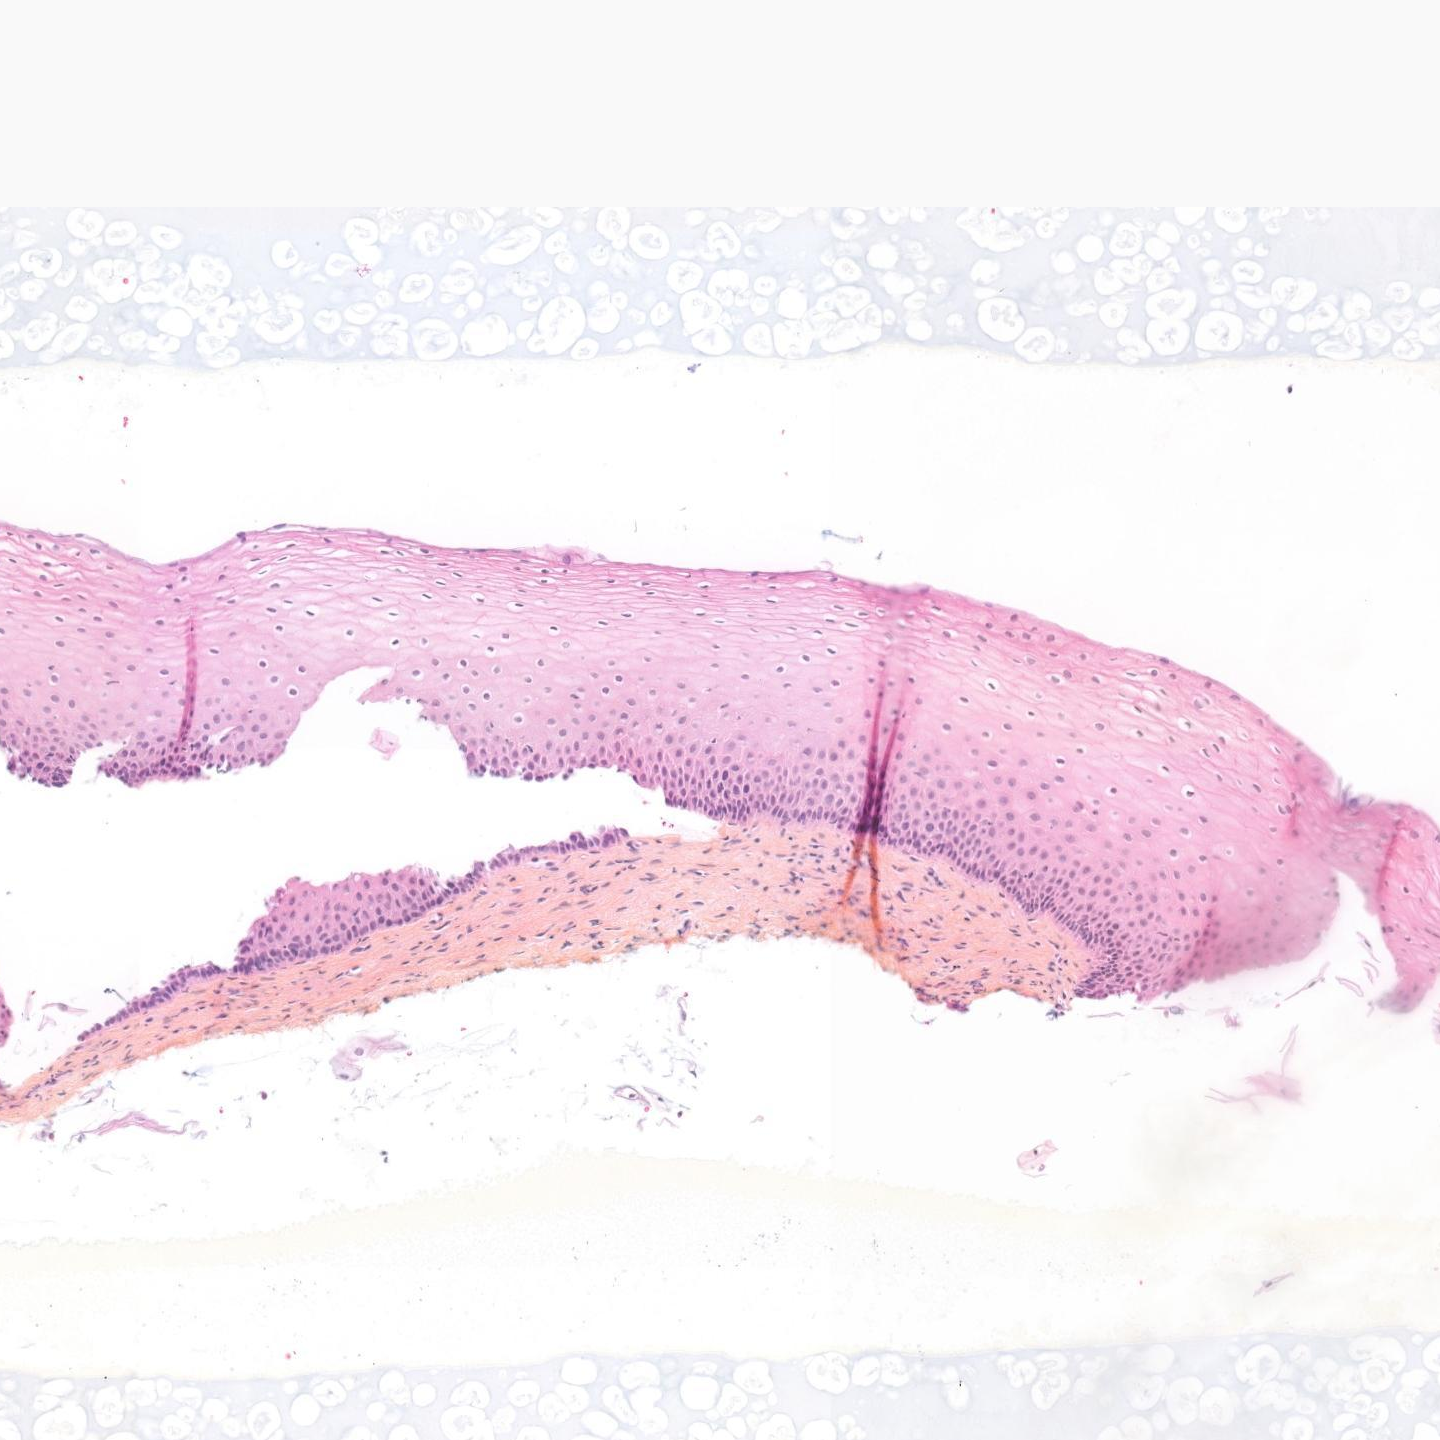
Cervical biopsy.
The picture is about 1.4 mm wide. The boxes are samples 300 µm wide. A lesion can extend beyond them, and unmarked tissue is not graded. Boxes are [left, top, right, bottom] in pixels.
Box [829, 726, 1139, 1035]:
Benign.